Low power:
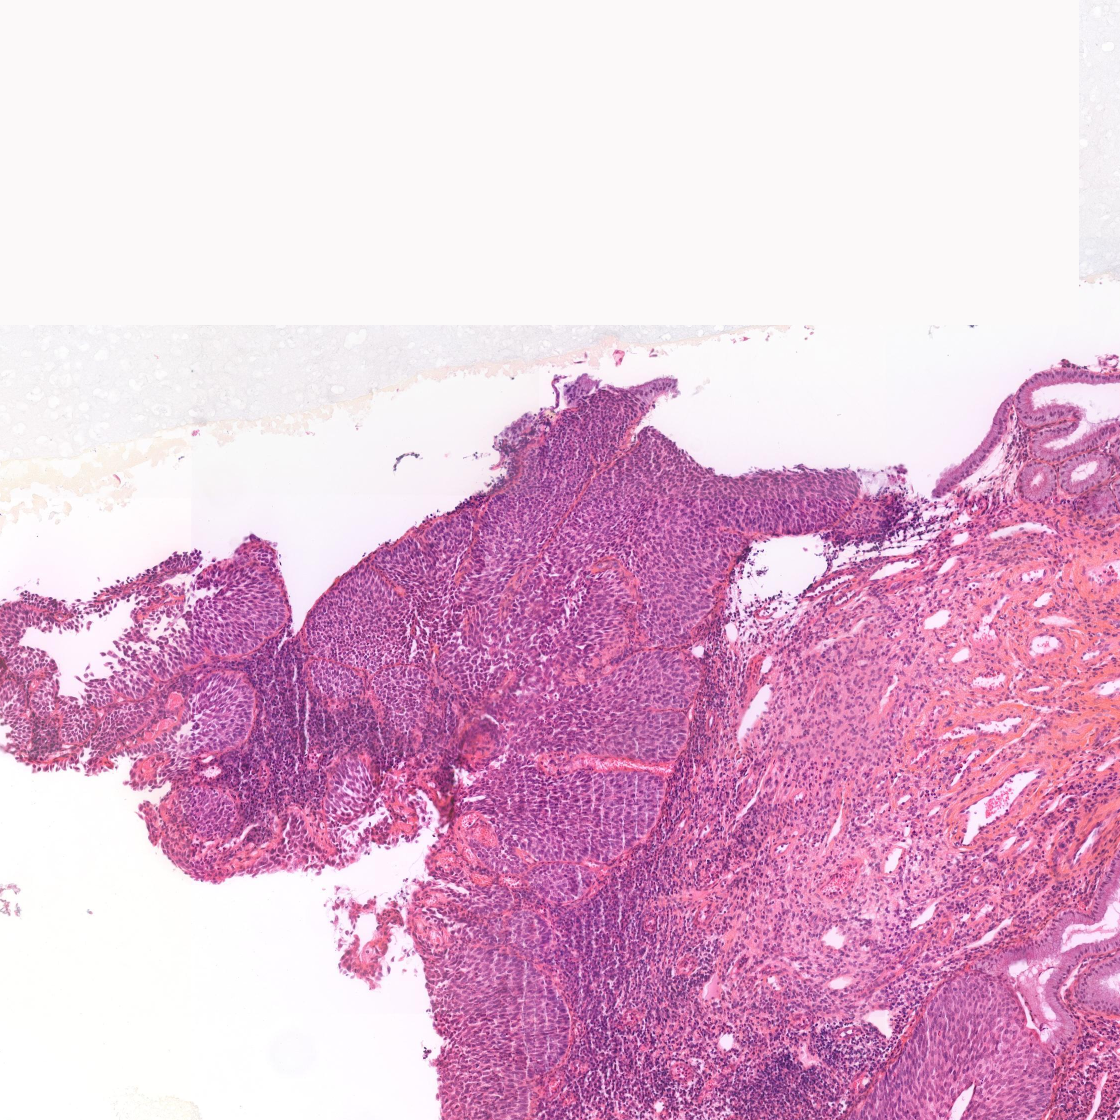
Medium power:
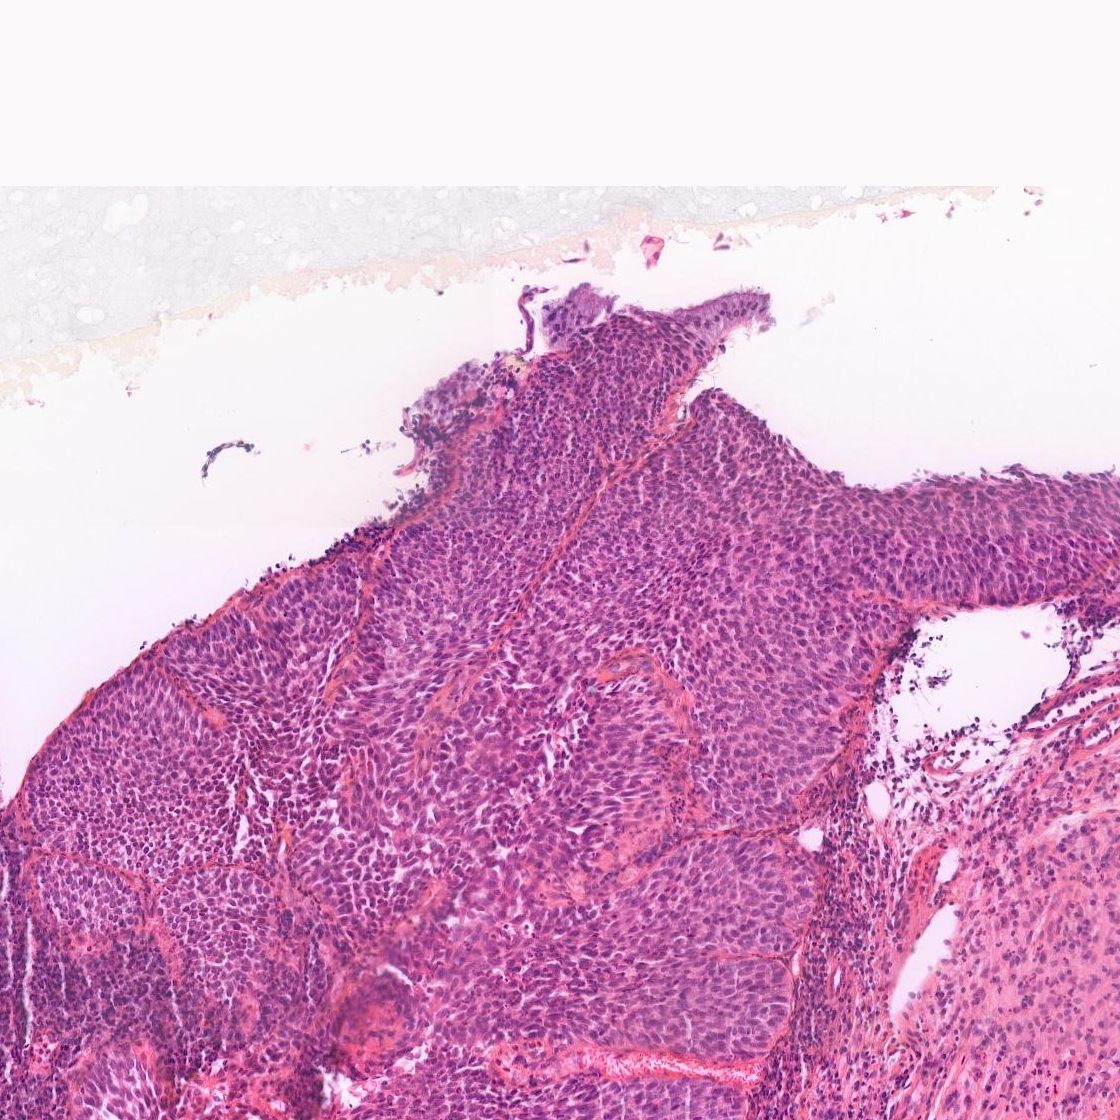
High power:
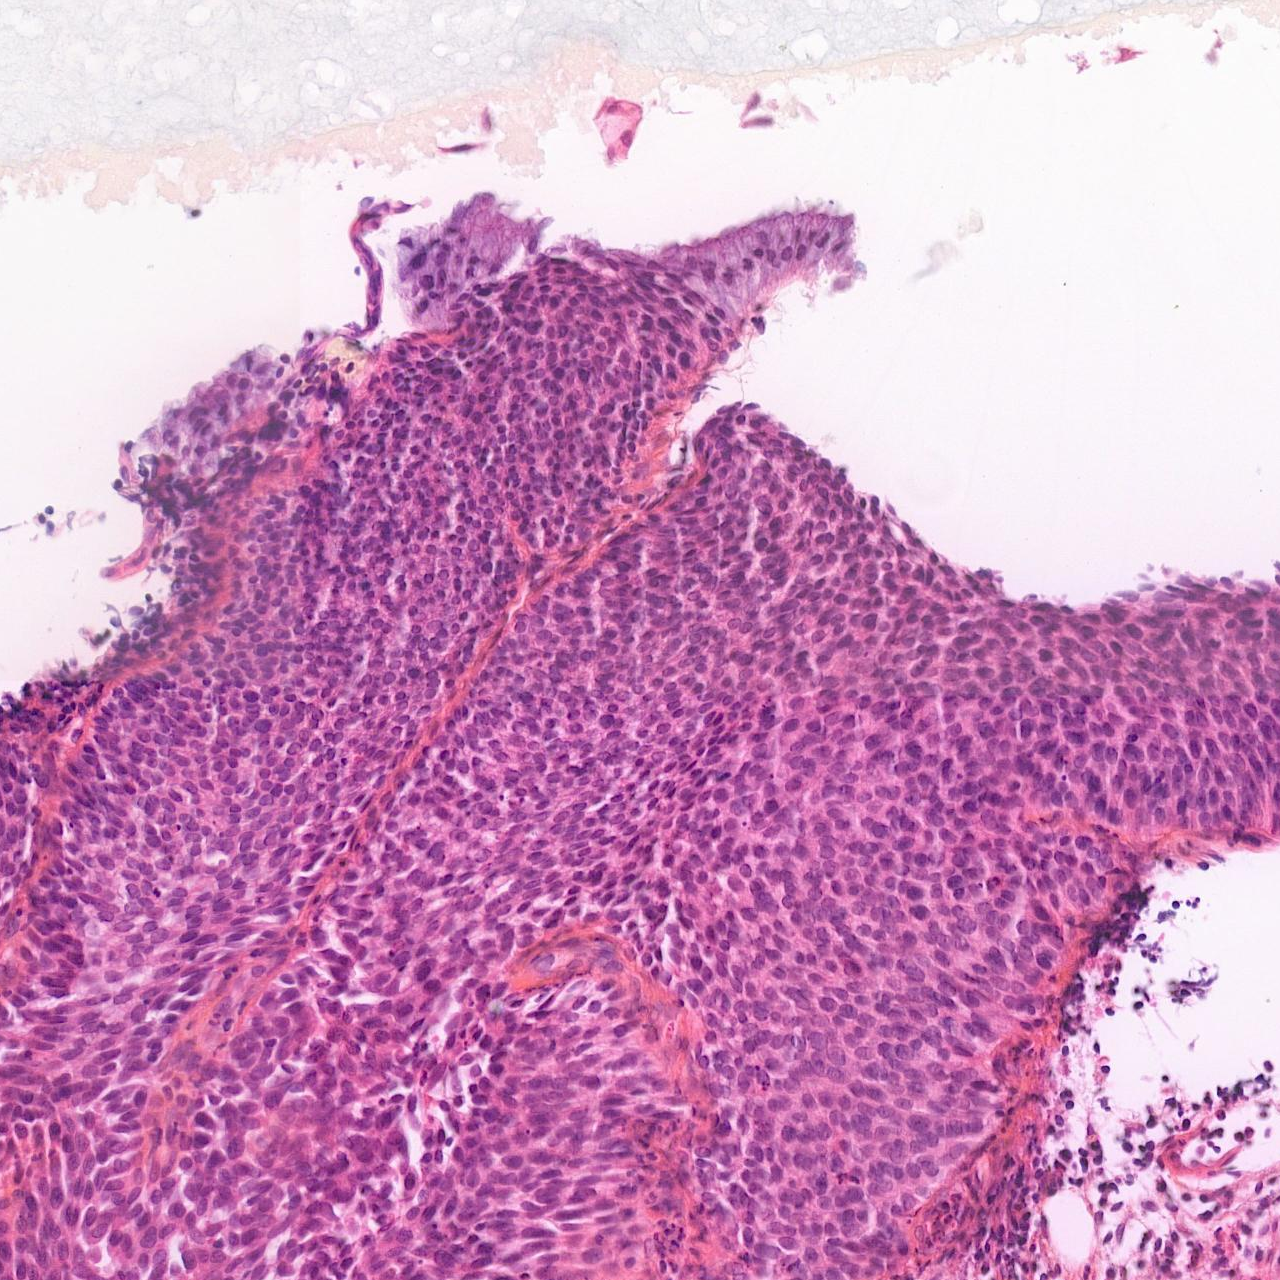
Biopsy of the uterine cervix.
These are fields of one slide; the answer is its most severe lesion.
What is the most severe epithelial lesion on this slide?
High-grade squamous intraepithelial lesion.